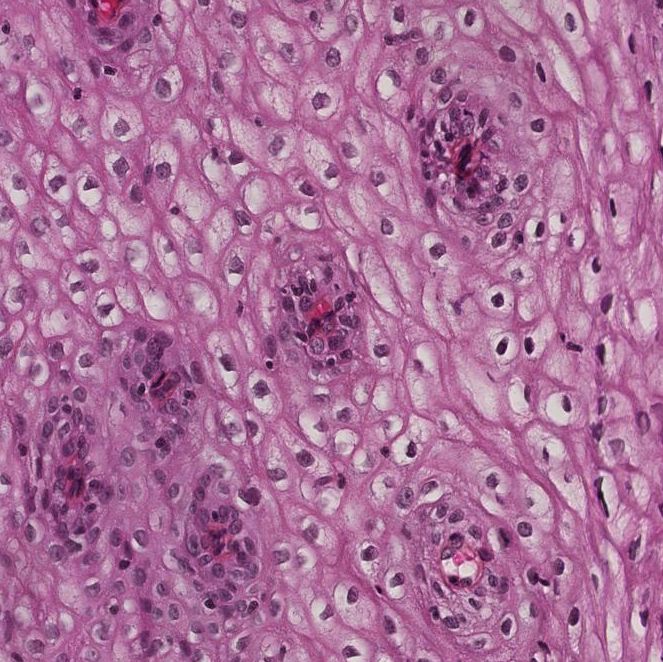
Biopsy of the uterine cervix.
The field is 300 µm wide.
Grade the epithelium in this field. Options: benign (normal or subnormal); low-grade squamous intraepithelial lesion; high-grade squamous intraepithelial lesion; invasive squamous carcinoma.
Benign (normal or subnormal).